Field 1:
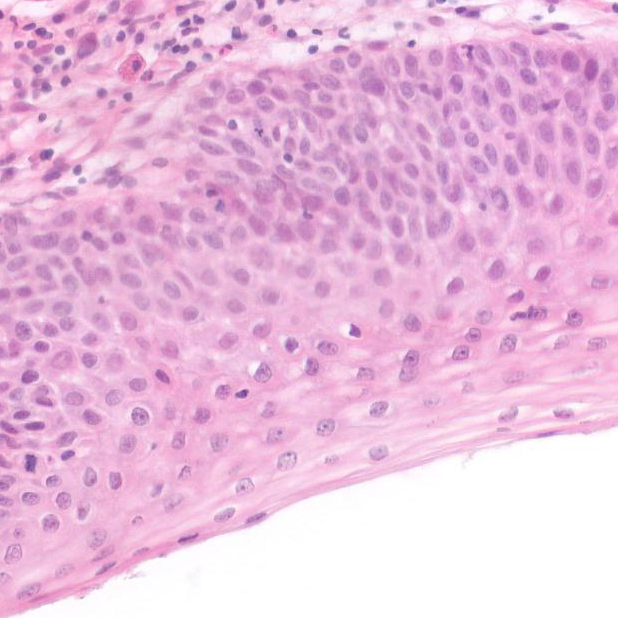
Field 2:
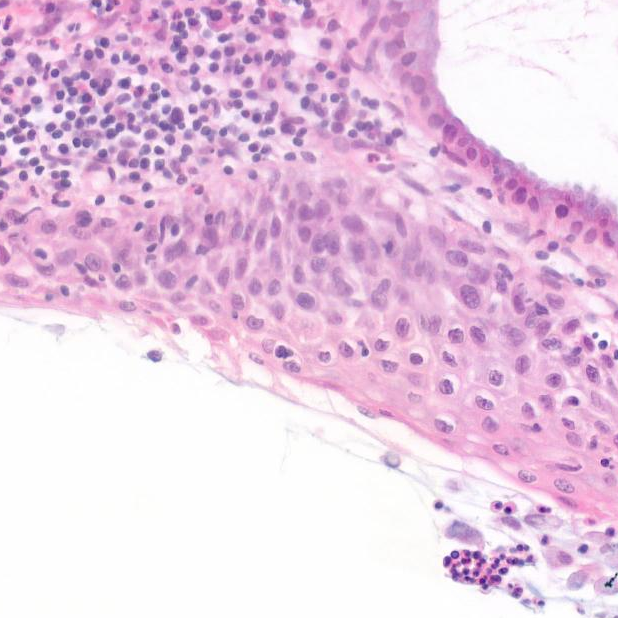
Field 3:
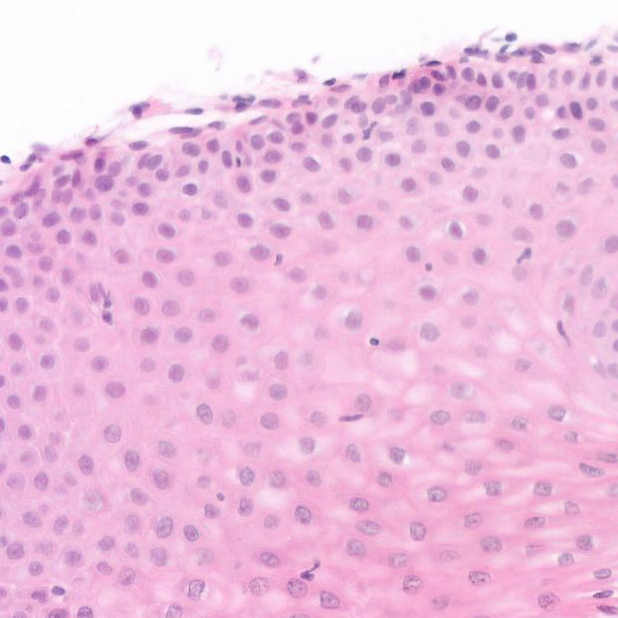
Biopsy of the uterine cervix.
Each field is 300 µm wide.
Field 1: benign.
Field 2: benign.
Field 3: benign.